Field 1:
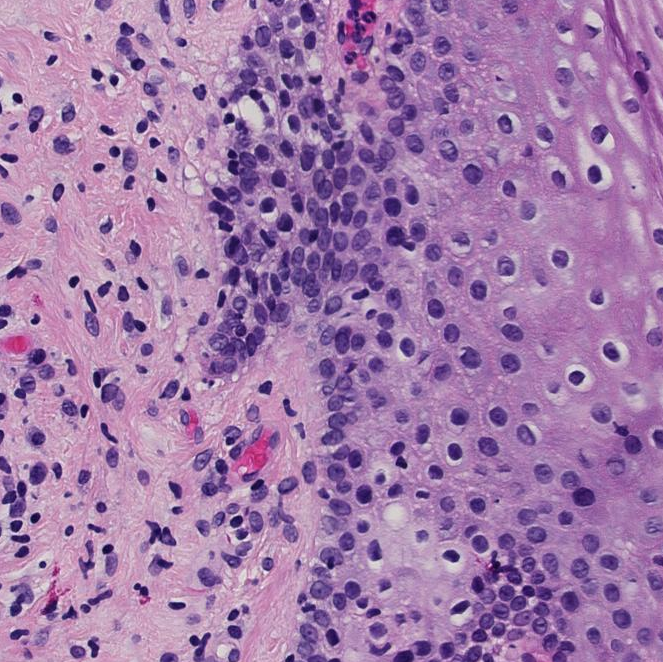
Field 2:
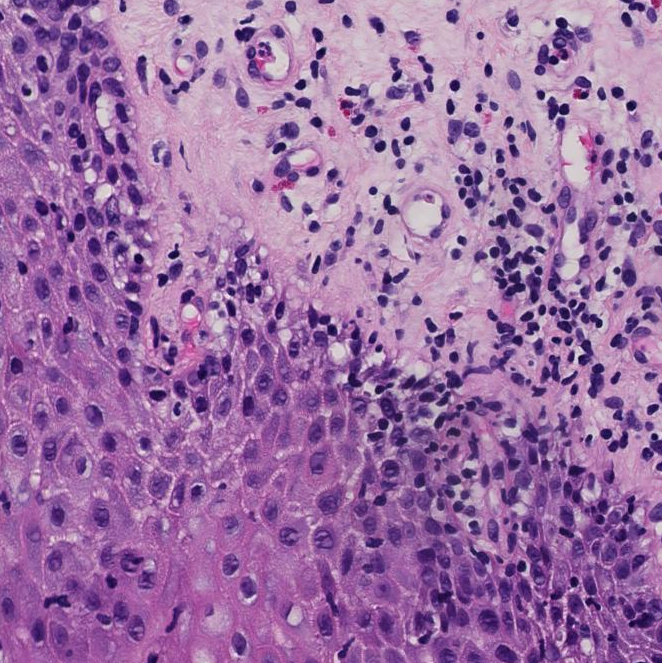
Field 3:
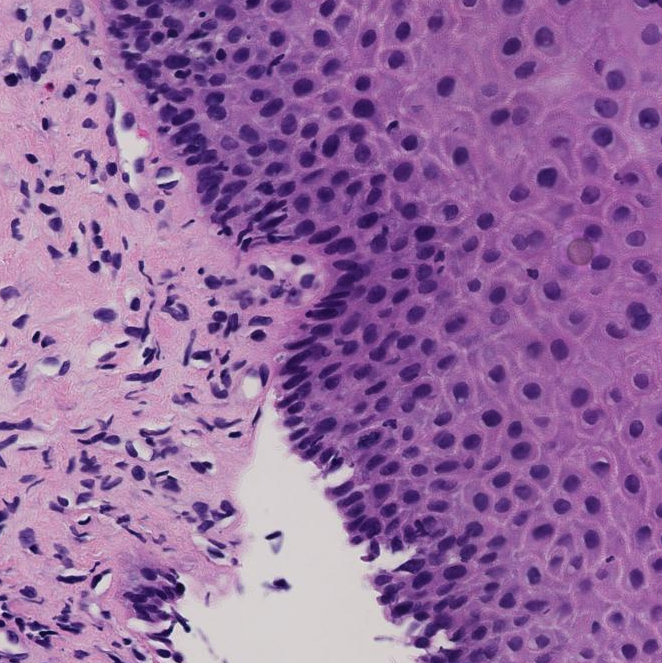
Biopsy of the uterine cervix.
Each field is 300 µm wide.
Field 1: benign (normal or subnormal).
Field 2: benign (normal or subnormal).
Field 3: benign (normal or subnormal).